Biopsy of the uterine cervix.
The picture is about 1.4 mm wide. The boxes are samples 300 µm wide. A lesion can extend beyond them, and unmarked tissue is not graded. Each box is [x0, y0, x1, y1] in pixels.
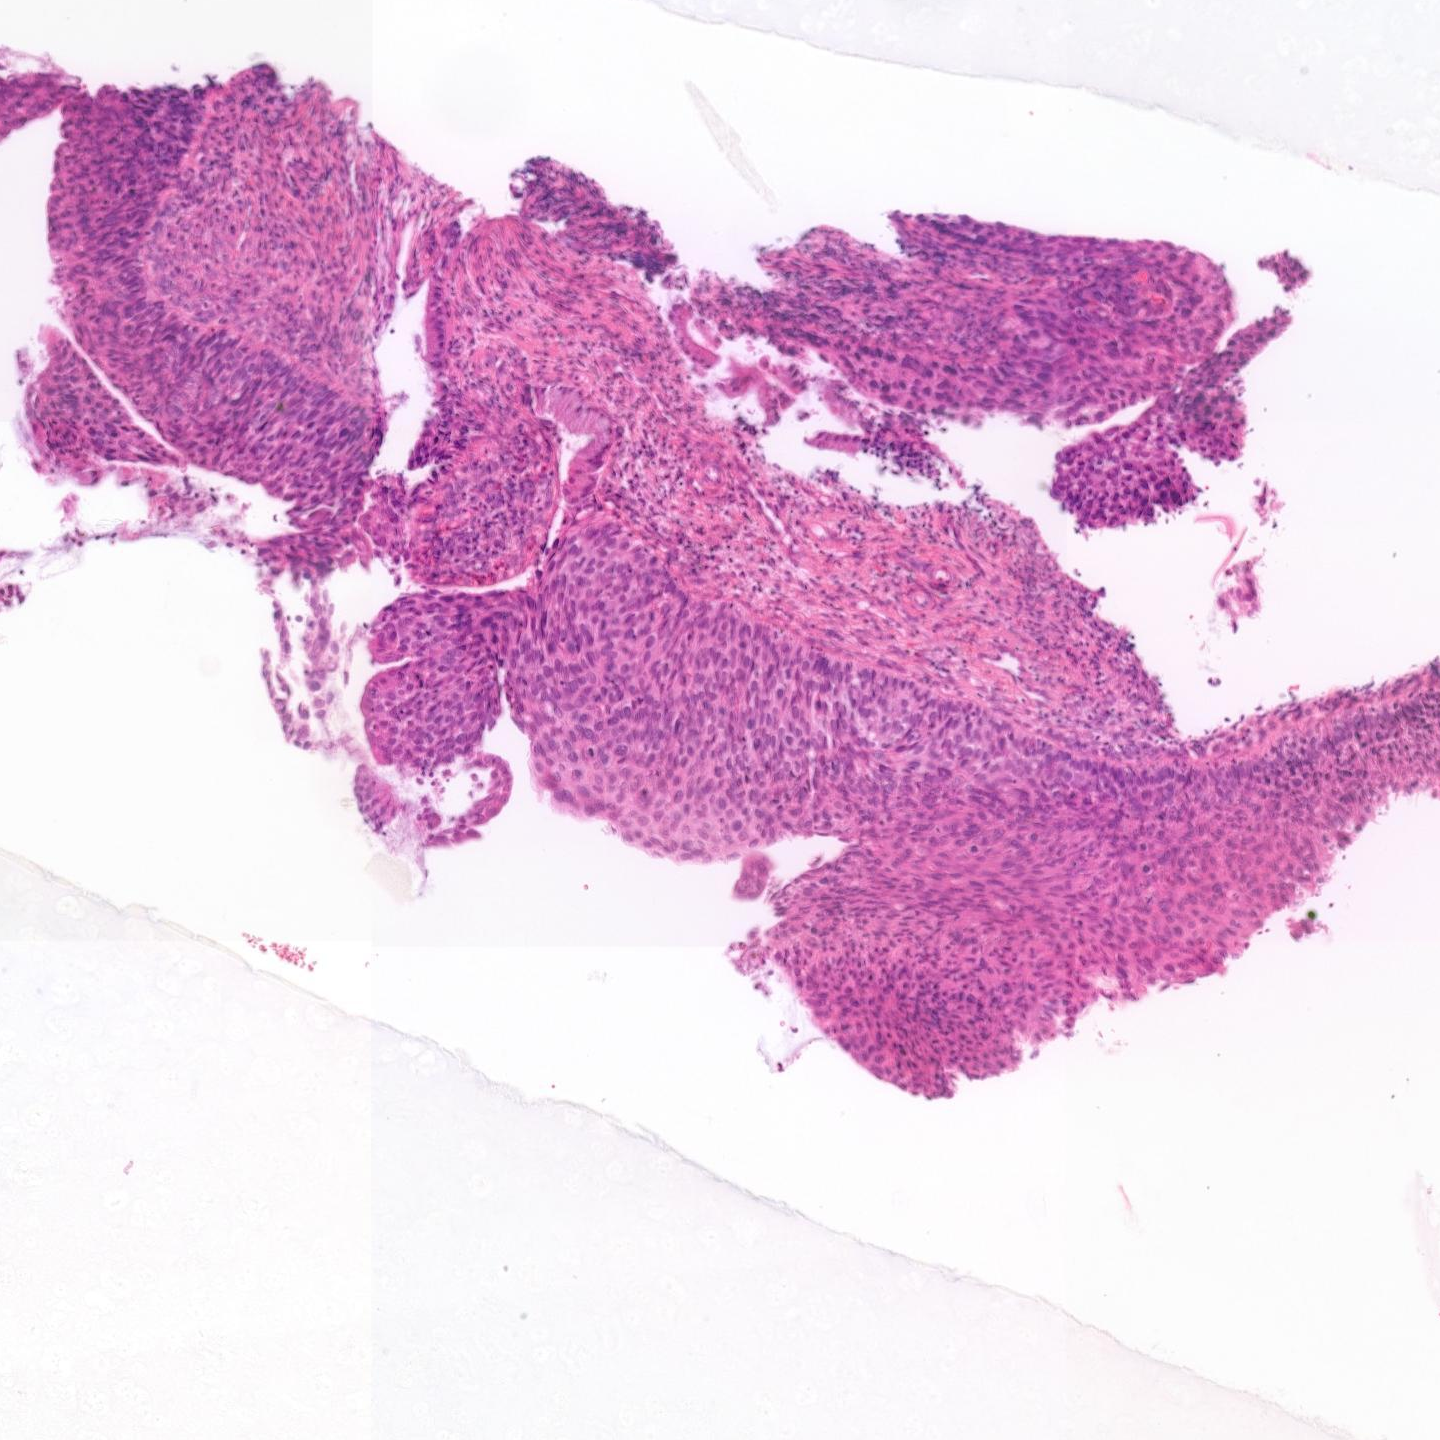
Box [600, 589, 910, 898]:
HSIL (high-grade squamous intraepithelial lesion).
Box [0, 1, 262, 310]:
HSIL (high-grade squamous intraepithelial lesion).
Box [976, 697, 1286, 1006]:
HSIL (high-grade squamous intraepithelial lesion).
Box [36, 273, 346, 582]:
HSIL (high-grade squamous intraepithelial lesion).
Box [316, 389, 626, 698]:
HSIL (high-grade squamous intraepithelial lesion).